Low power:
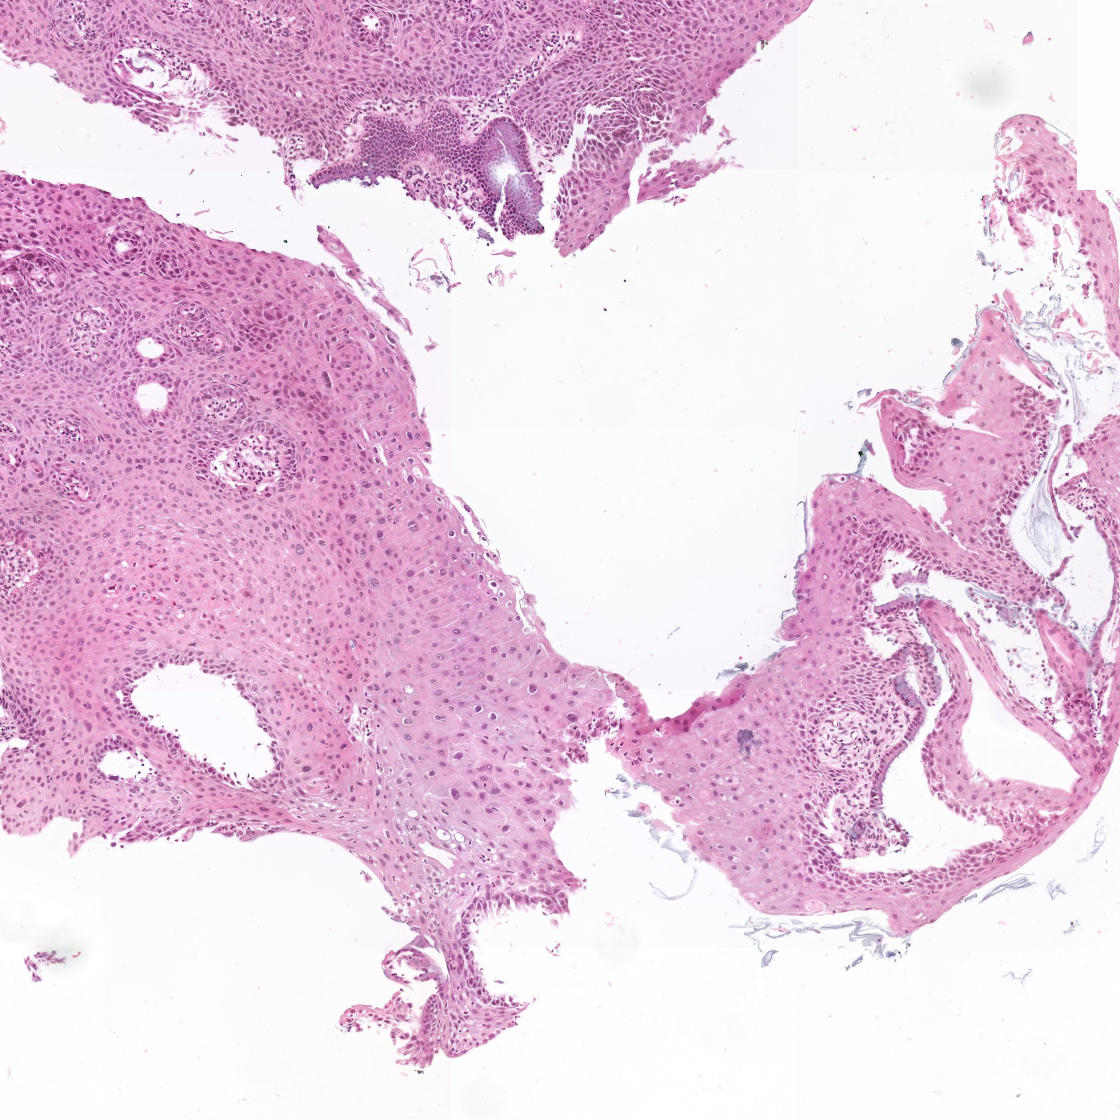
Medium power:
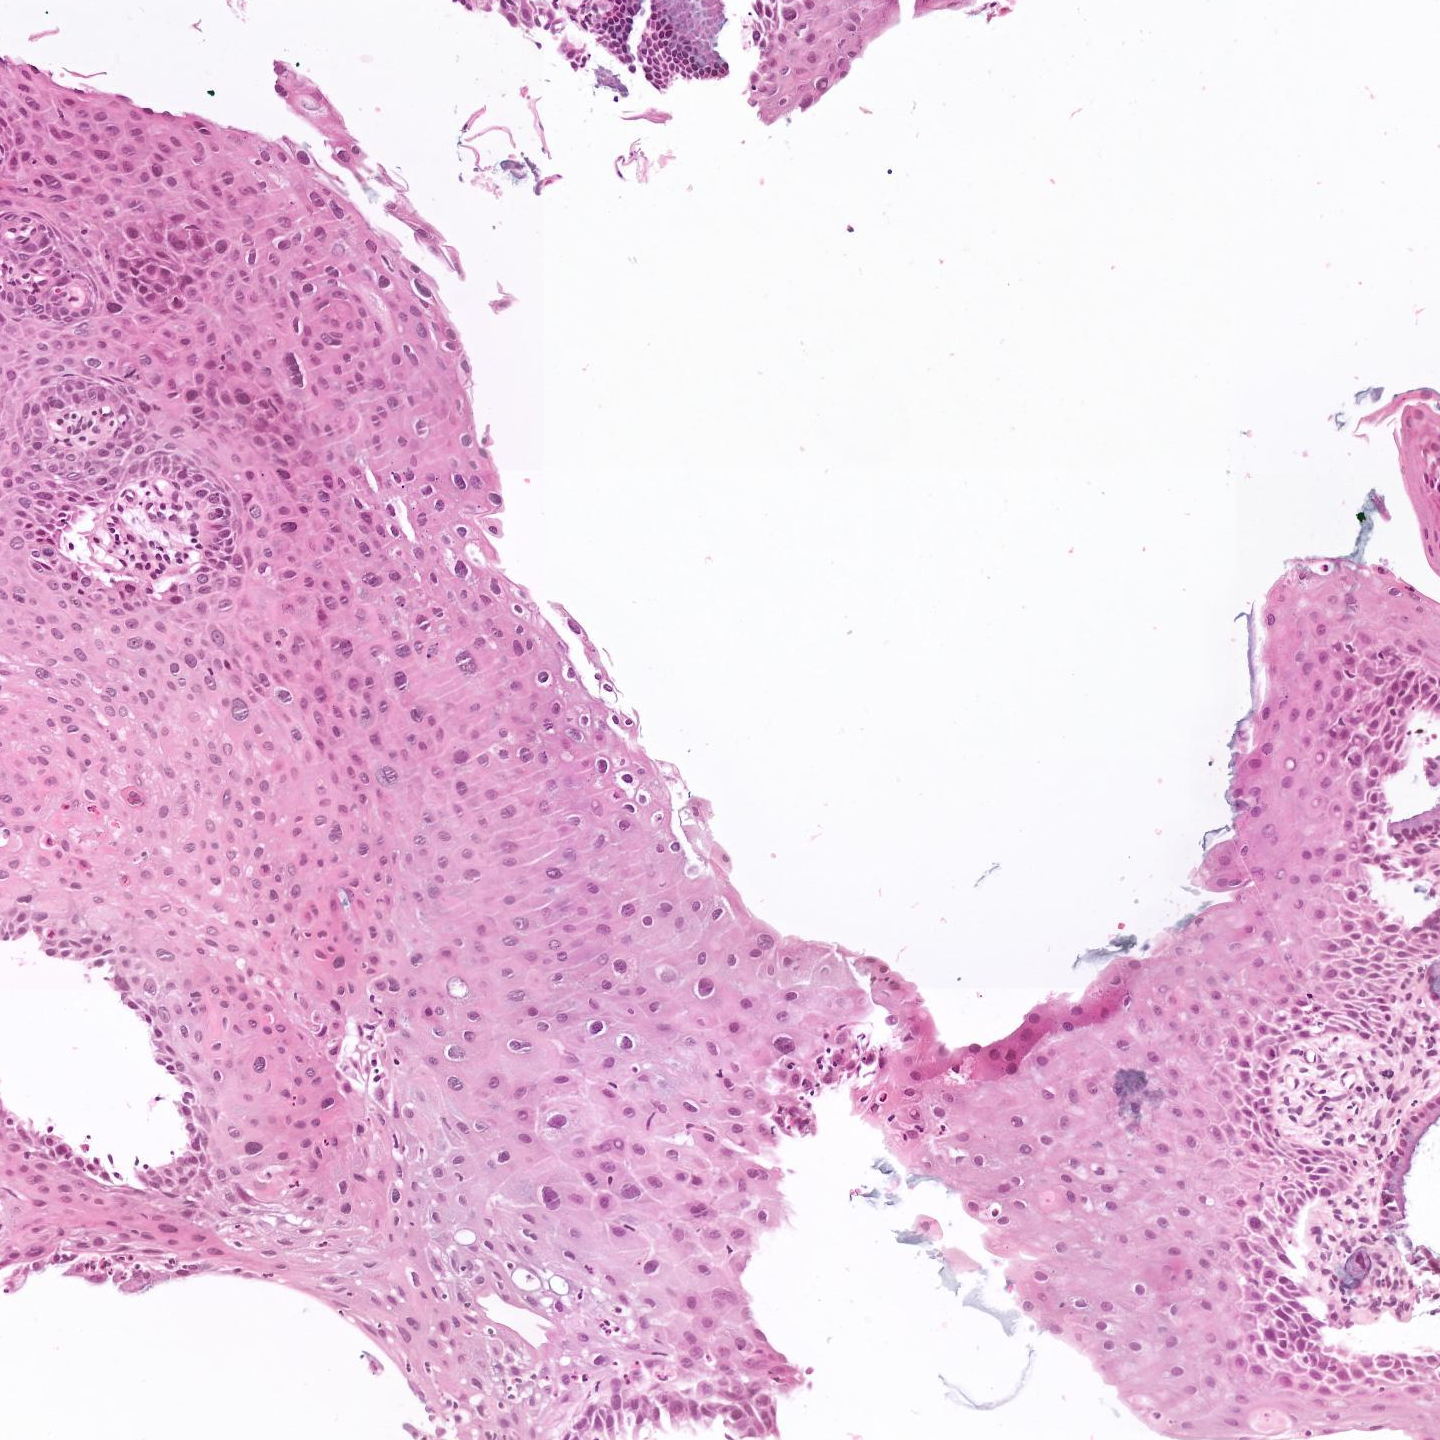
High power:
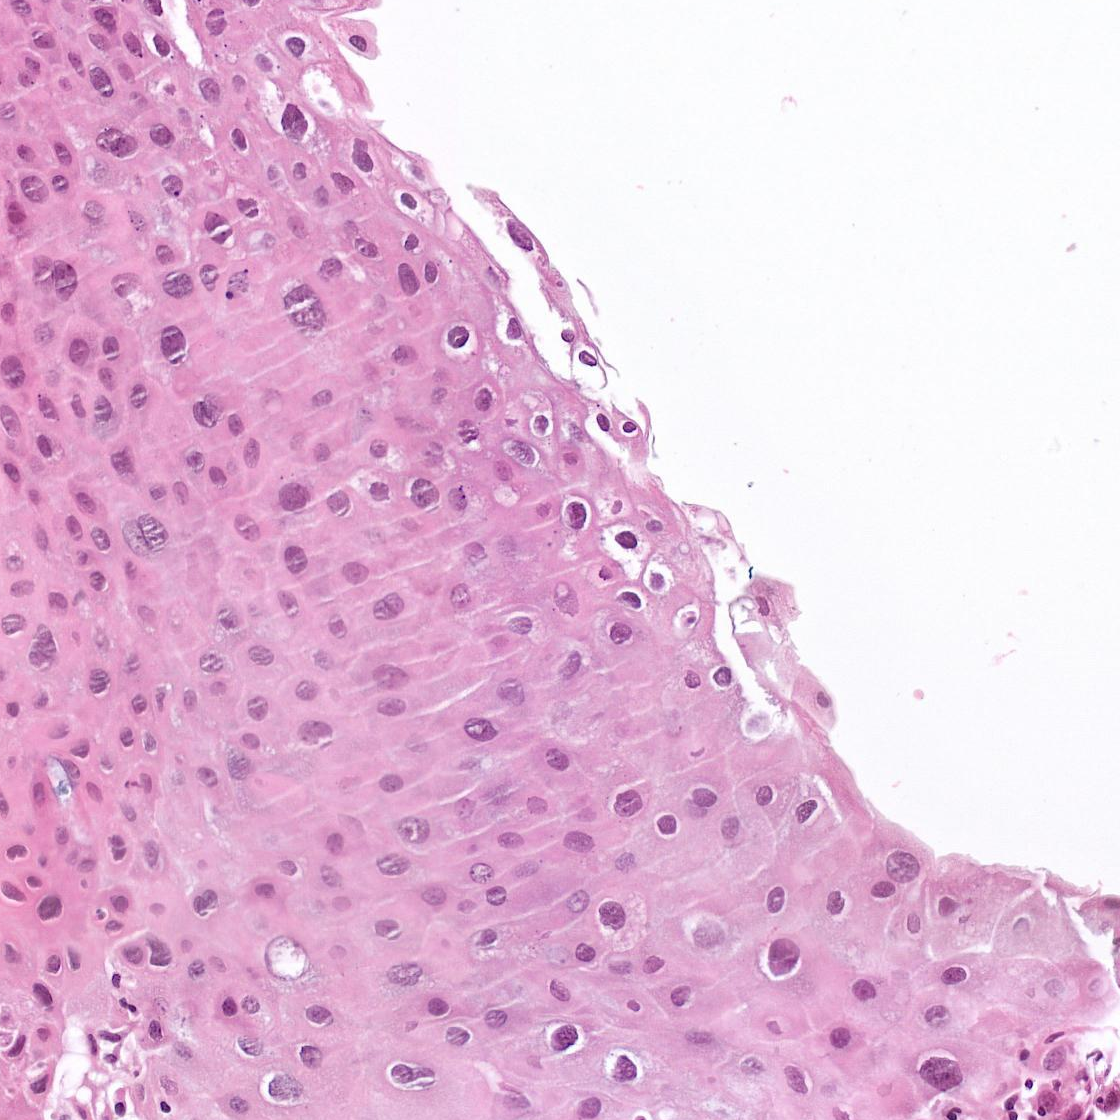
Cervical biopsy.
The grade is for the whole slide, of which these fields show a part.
Slide grade: LSIL (low-grade squamous intraepithelial lesion).